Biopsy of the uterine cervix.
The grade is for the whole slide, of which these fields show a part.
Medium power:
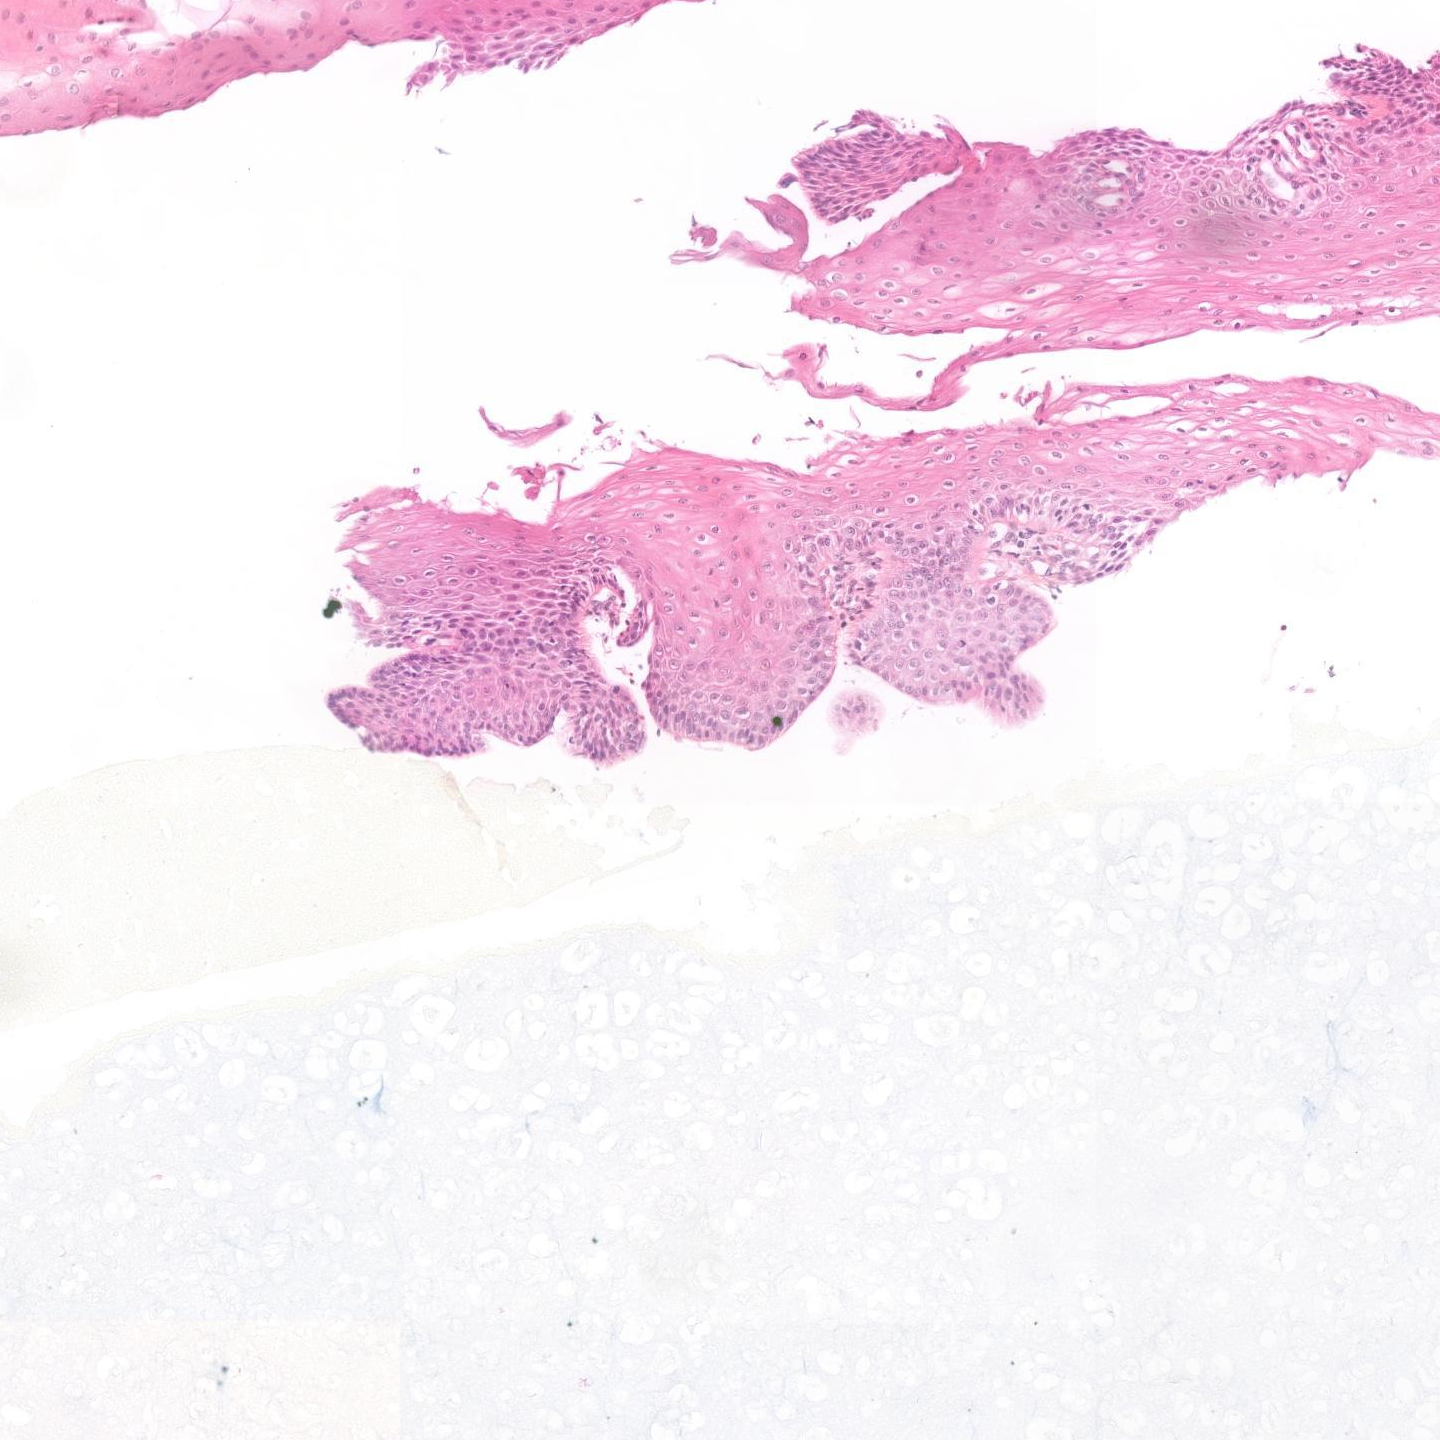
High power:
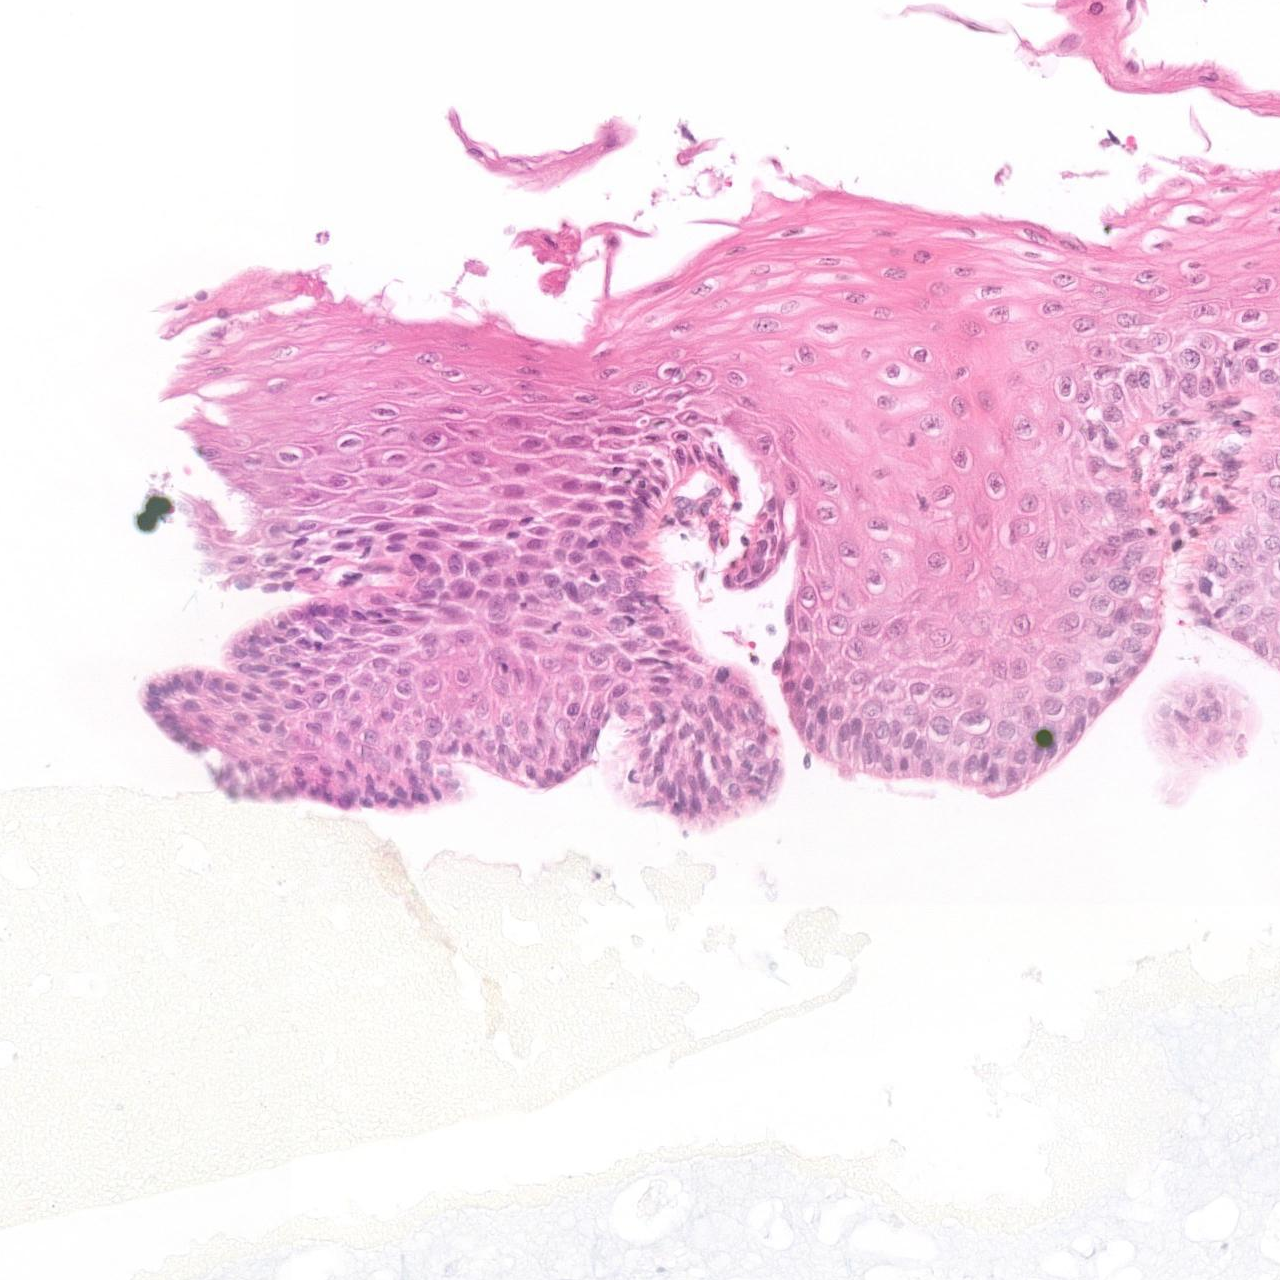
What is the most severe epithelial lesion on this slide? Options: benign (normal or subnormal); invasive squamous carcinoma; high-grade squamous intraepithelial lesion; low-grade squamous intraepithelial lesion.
Benign (normal or subnormal).